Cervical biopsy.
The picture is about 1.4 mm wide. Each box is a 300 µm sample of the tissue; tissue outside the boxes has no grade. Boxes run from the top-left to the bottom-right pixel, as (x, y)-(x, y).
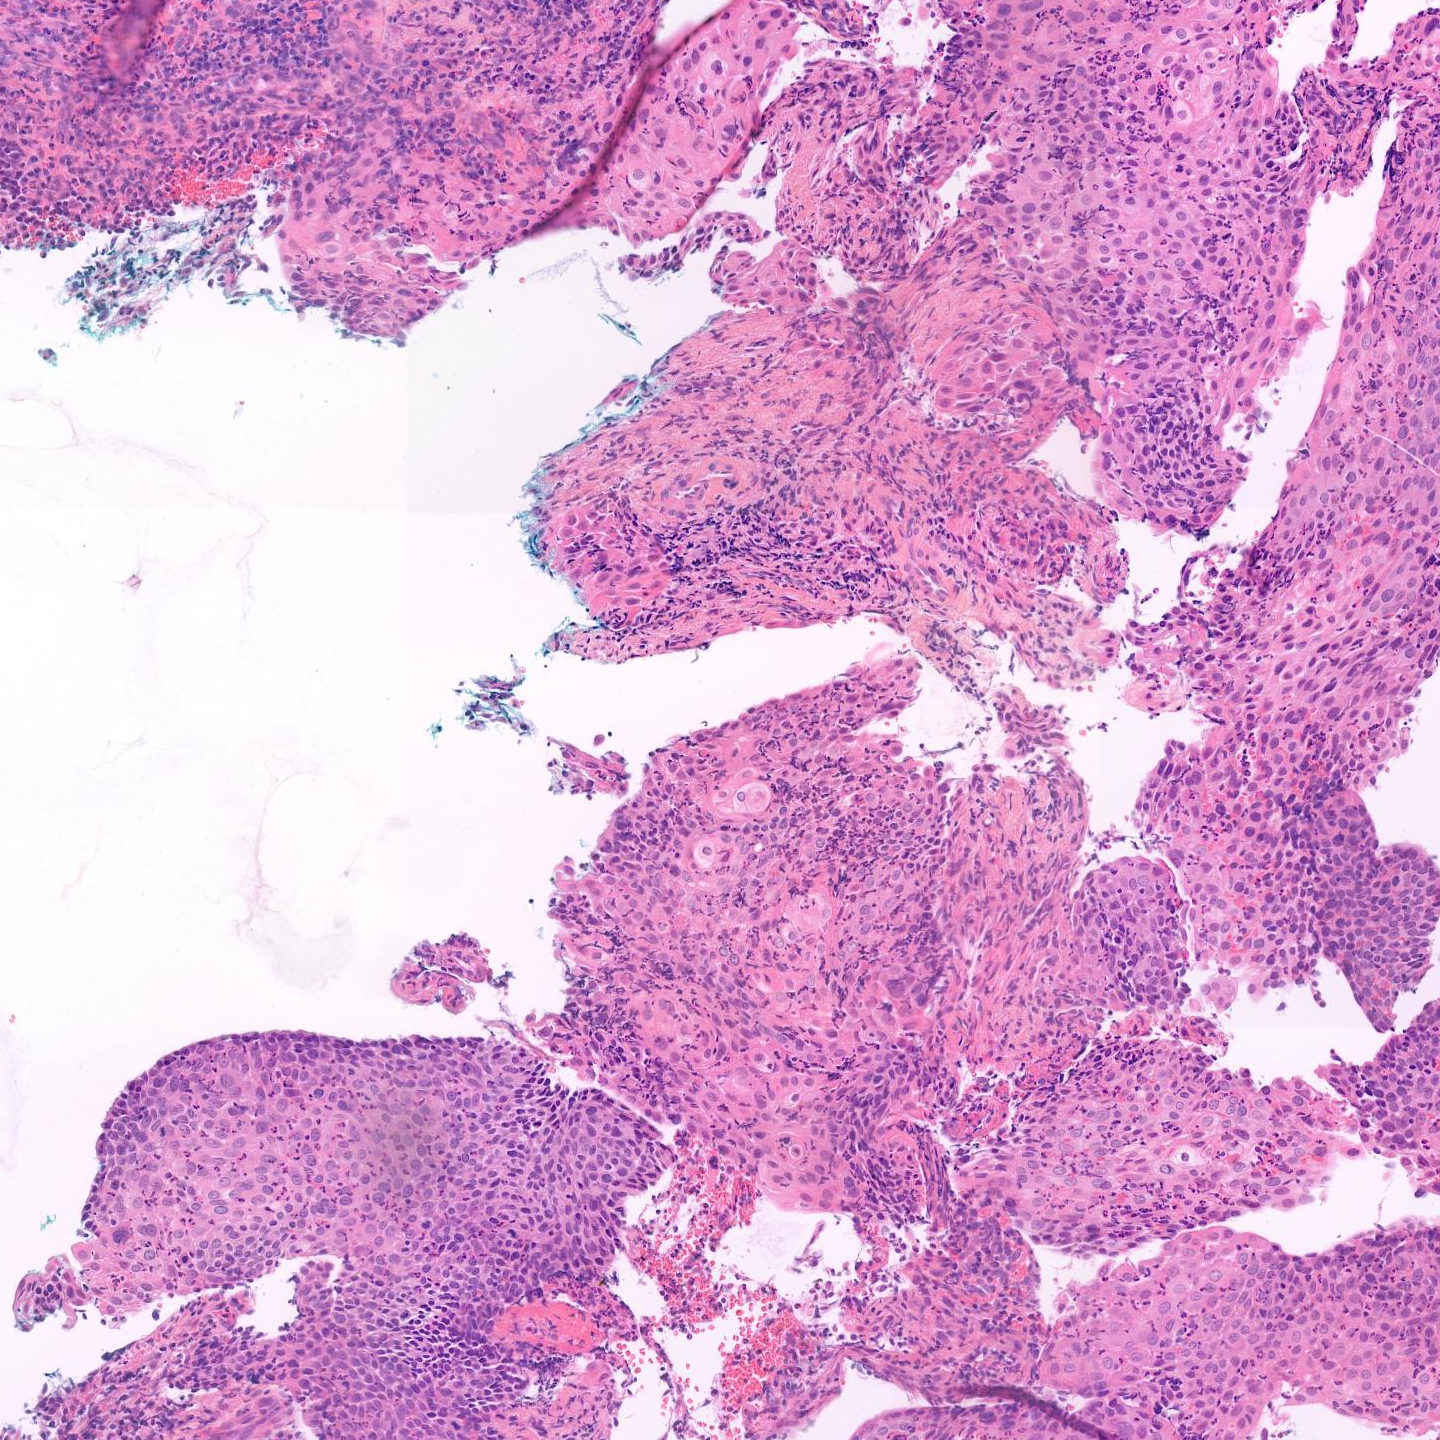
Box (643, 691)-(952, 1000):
Invasive squamous carcinoma.